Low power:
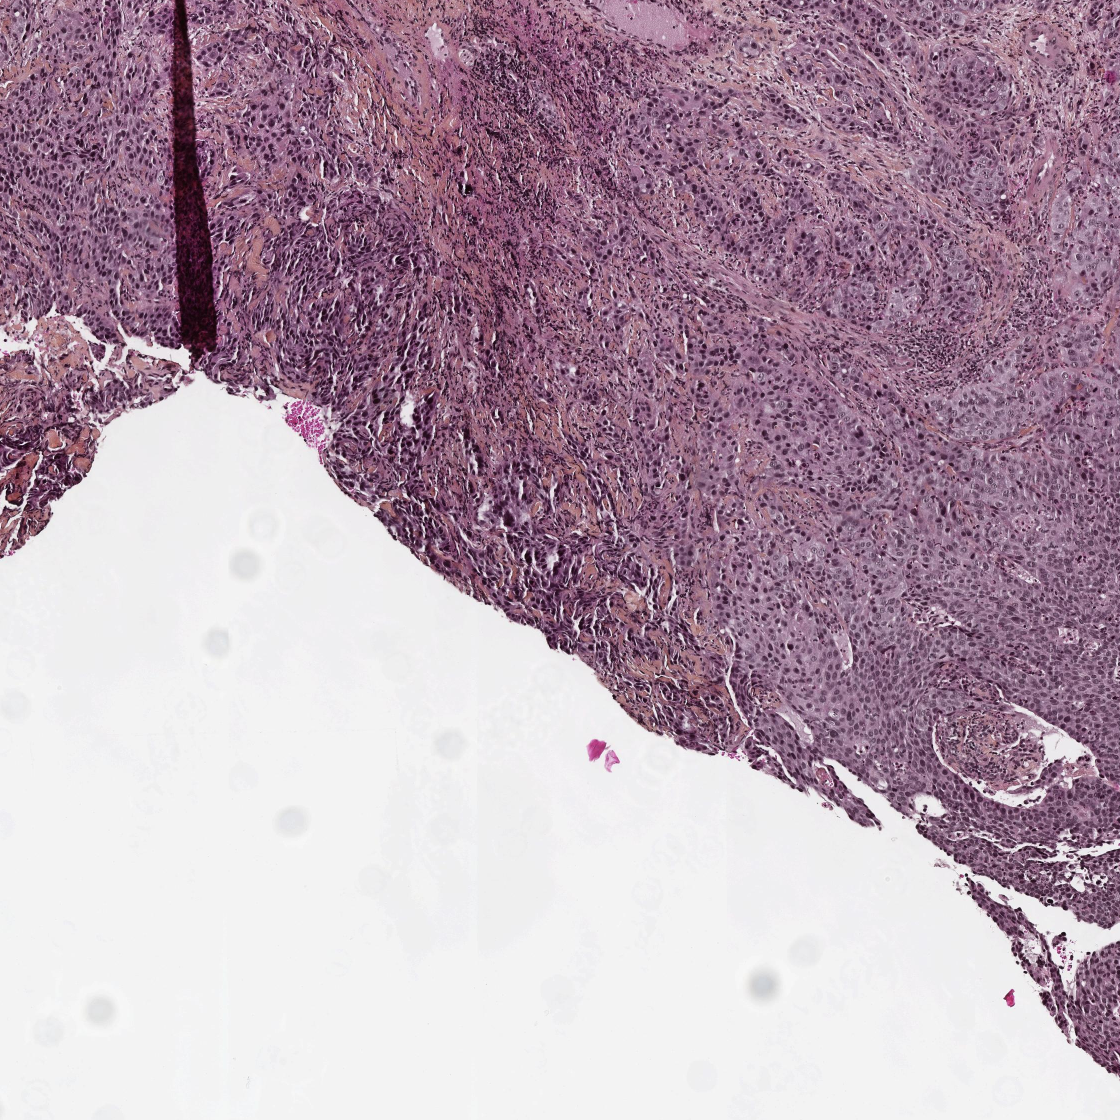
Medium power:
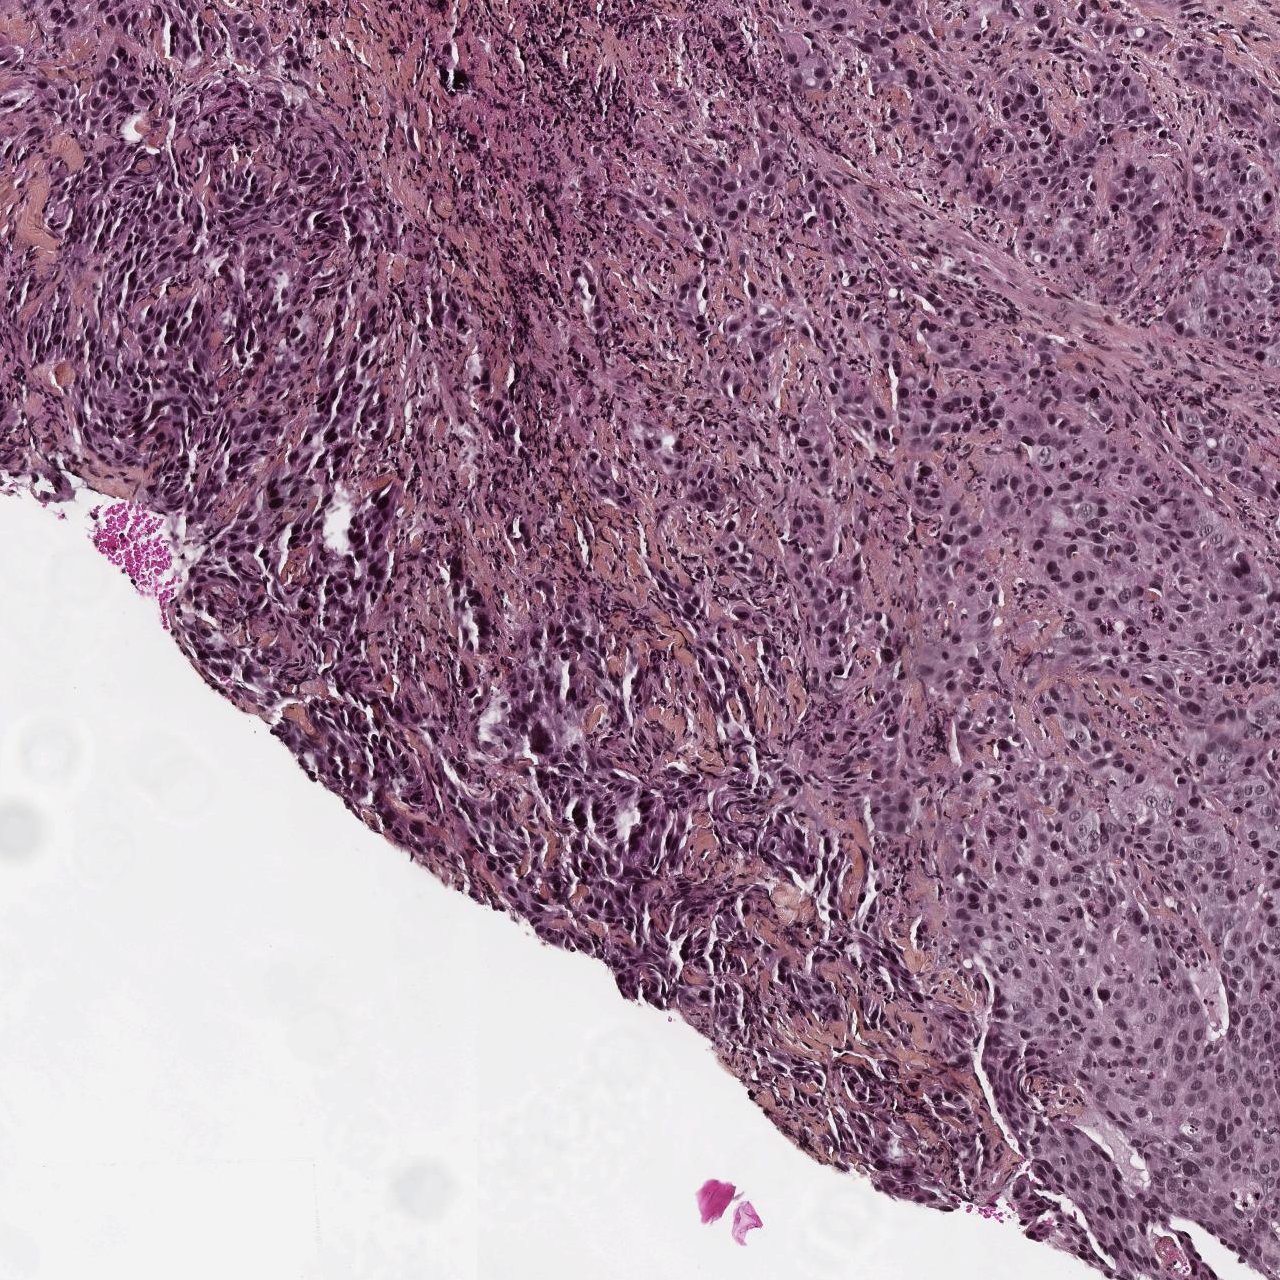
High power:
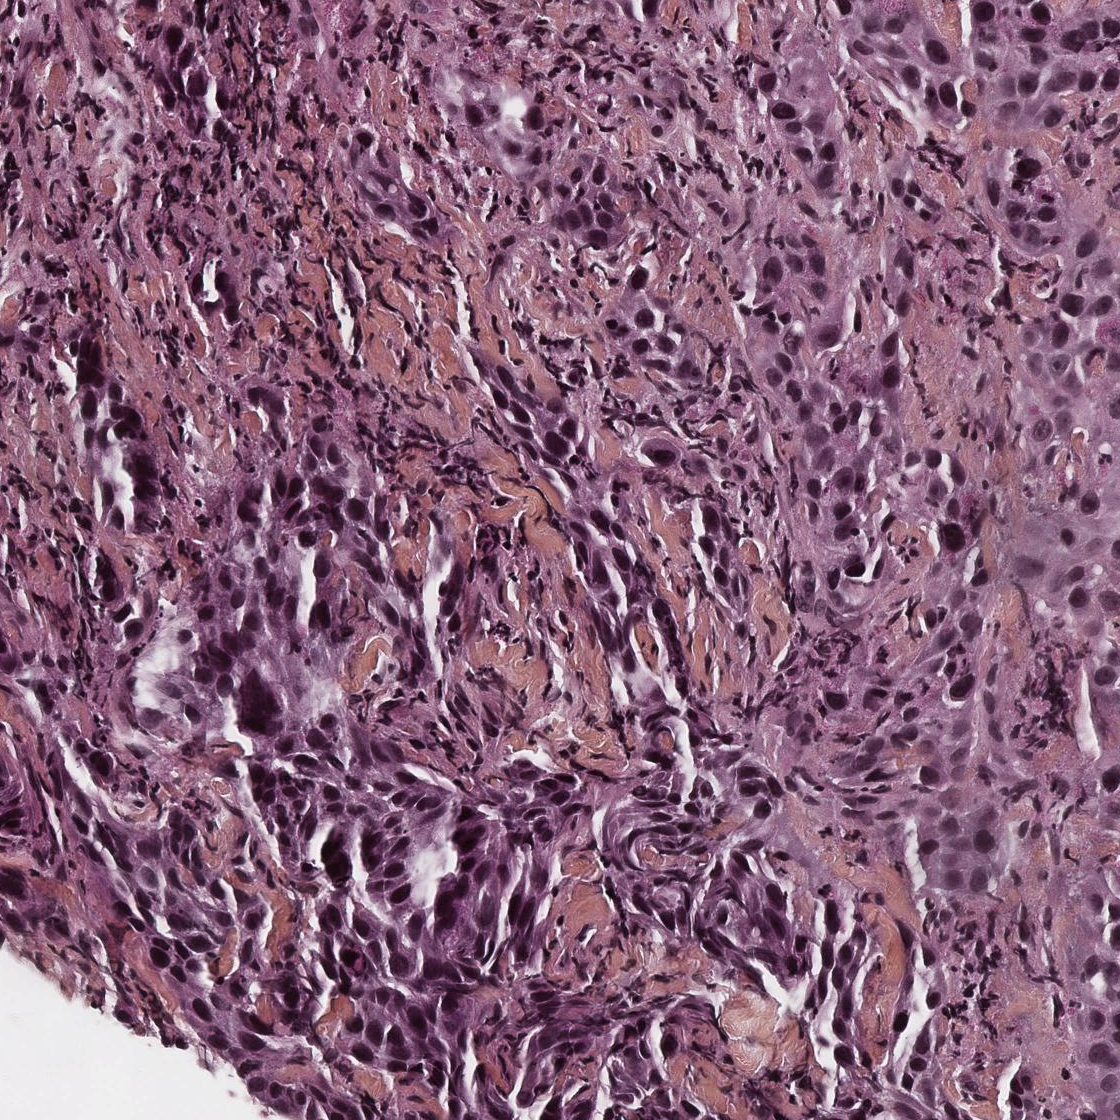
Biopsy of the uterine cervix.
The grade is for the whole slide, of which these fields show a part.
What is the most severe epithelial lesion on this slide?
Invasive squamous carcinoma.